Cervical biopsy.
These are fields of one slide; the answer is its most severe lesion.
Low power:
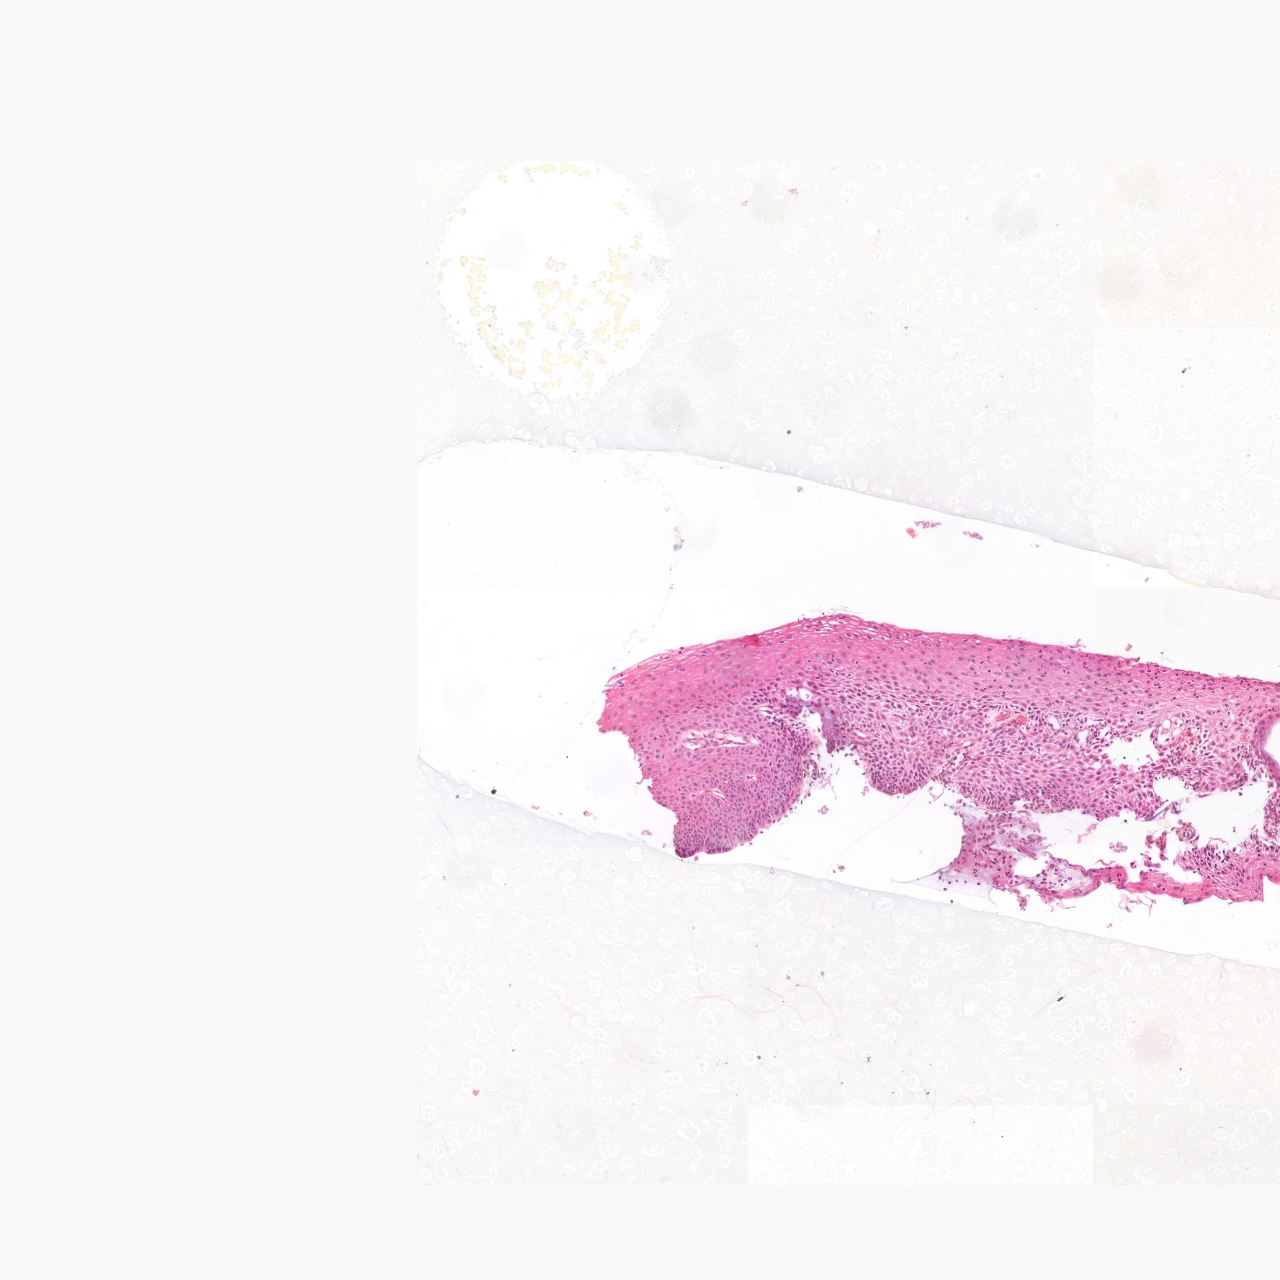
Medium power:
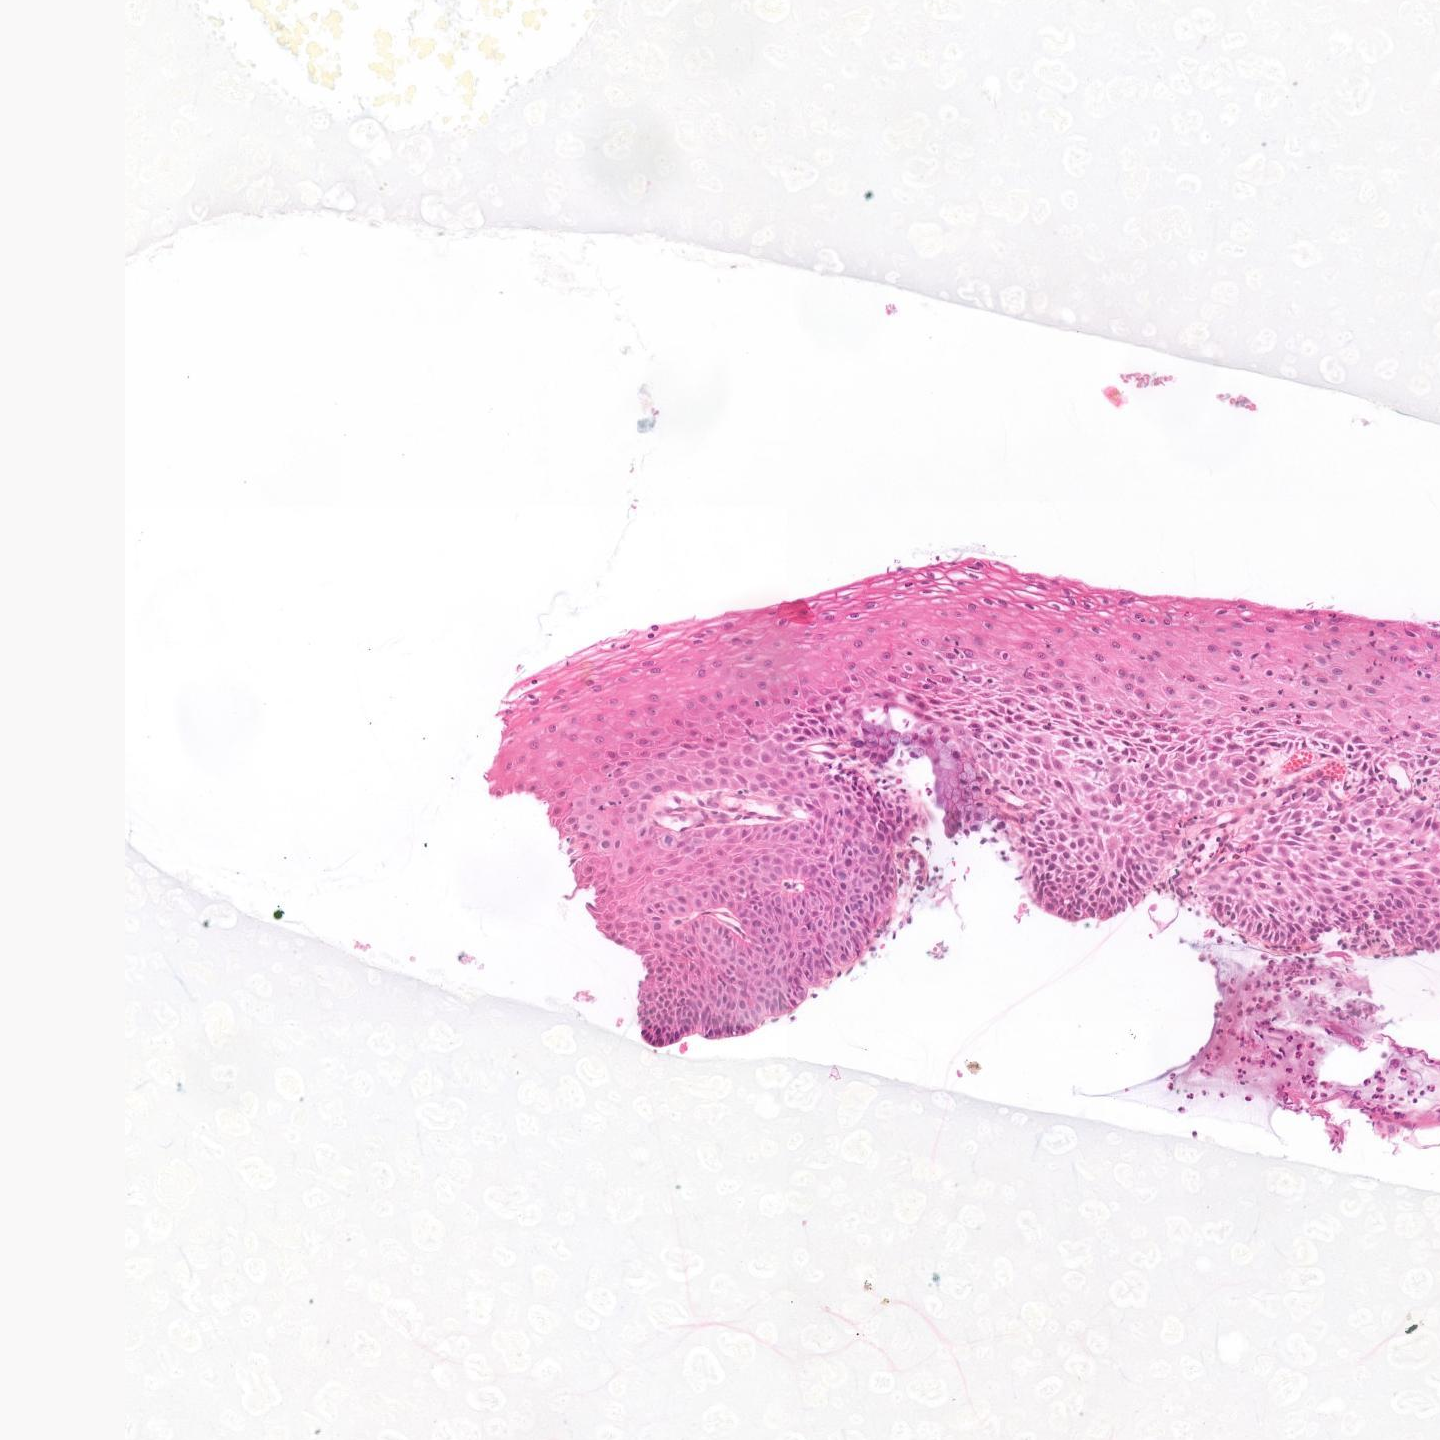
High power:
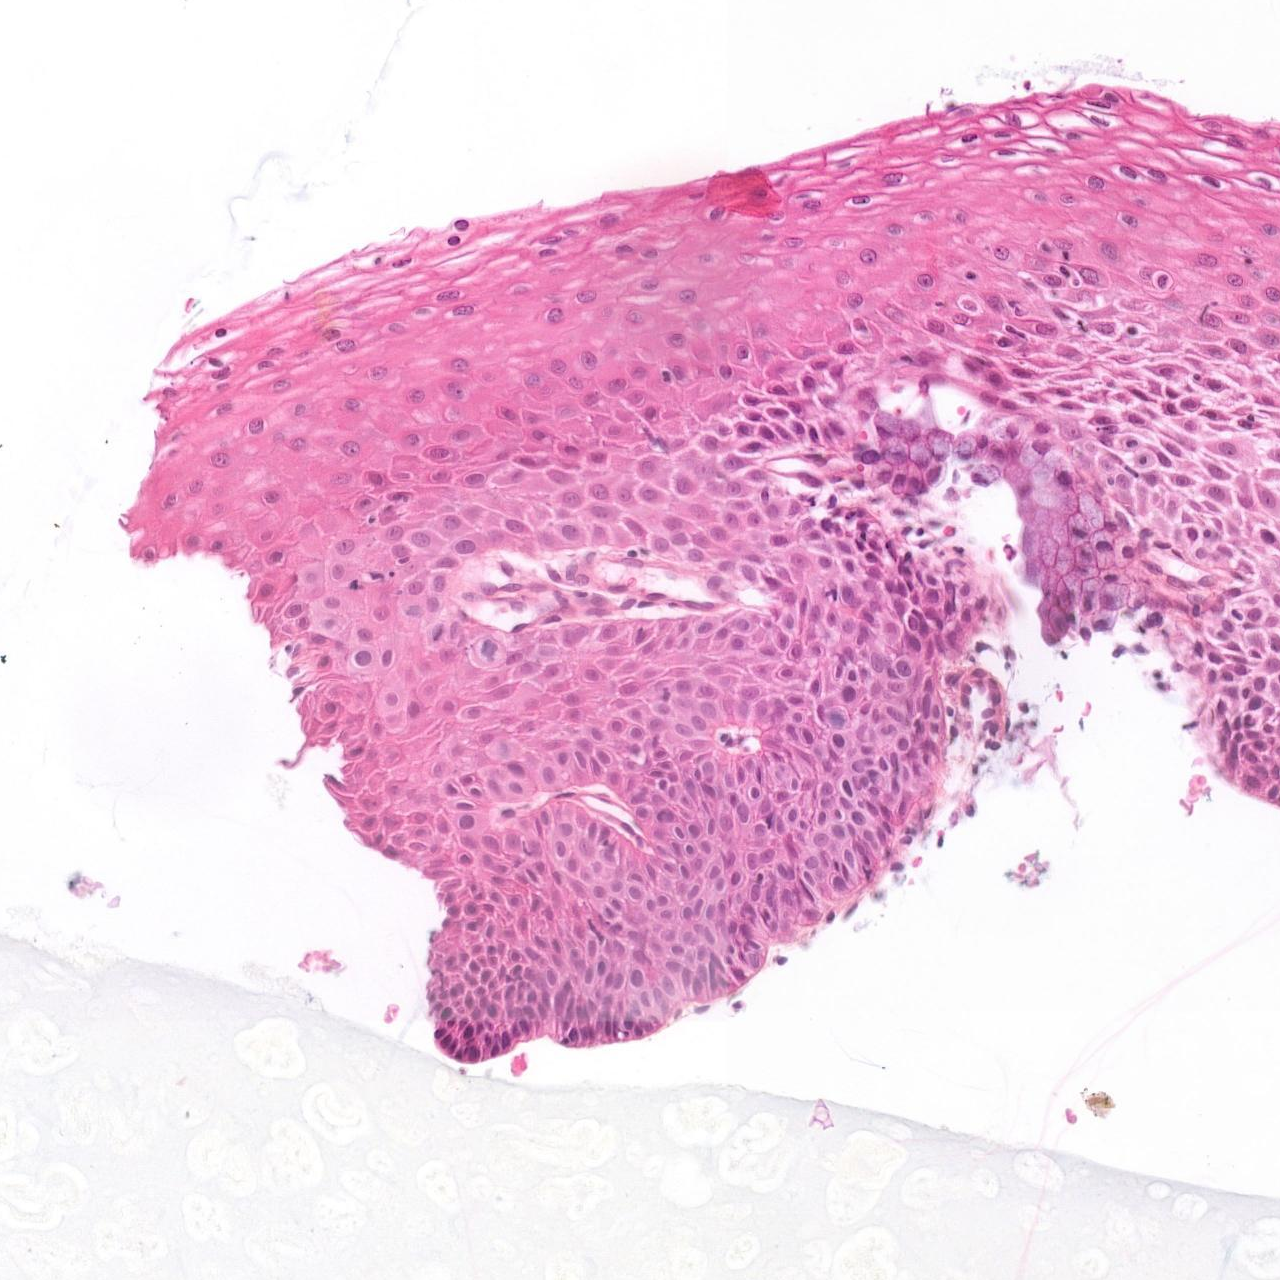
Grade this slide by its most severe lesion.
Most severe finding on the slide: benign.